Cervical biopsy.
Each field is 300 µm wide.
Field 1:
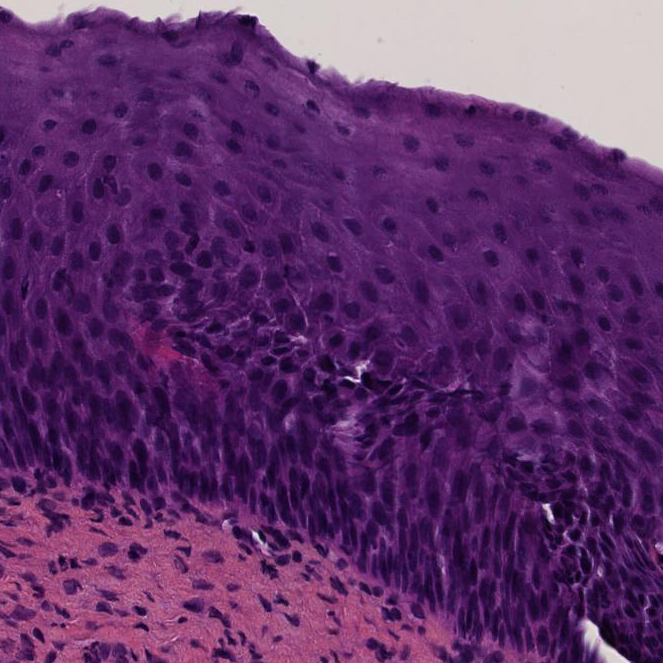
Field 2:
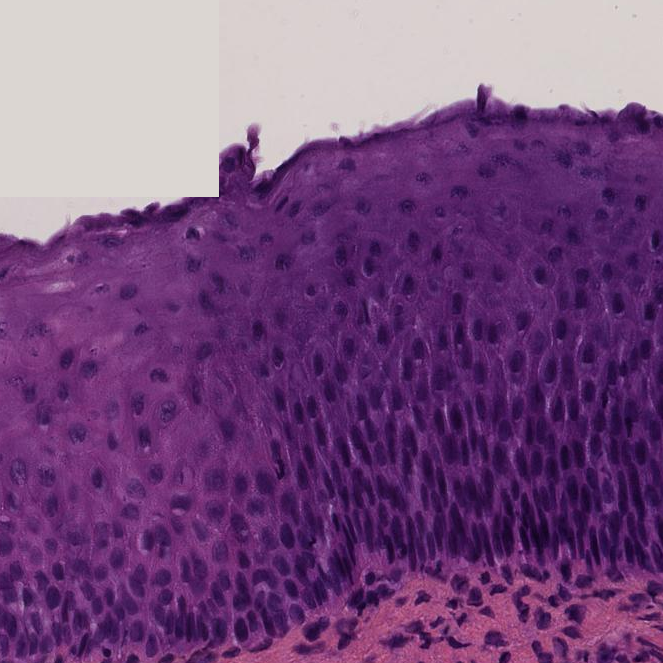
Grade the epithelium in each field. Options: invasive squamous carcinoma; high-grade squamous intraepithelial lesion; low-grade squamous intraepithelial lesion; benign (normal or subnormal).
Field 1: benign (normal or subnormal).
Field 2: benign (normal or subnormal).